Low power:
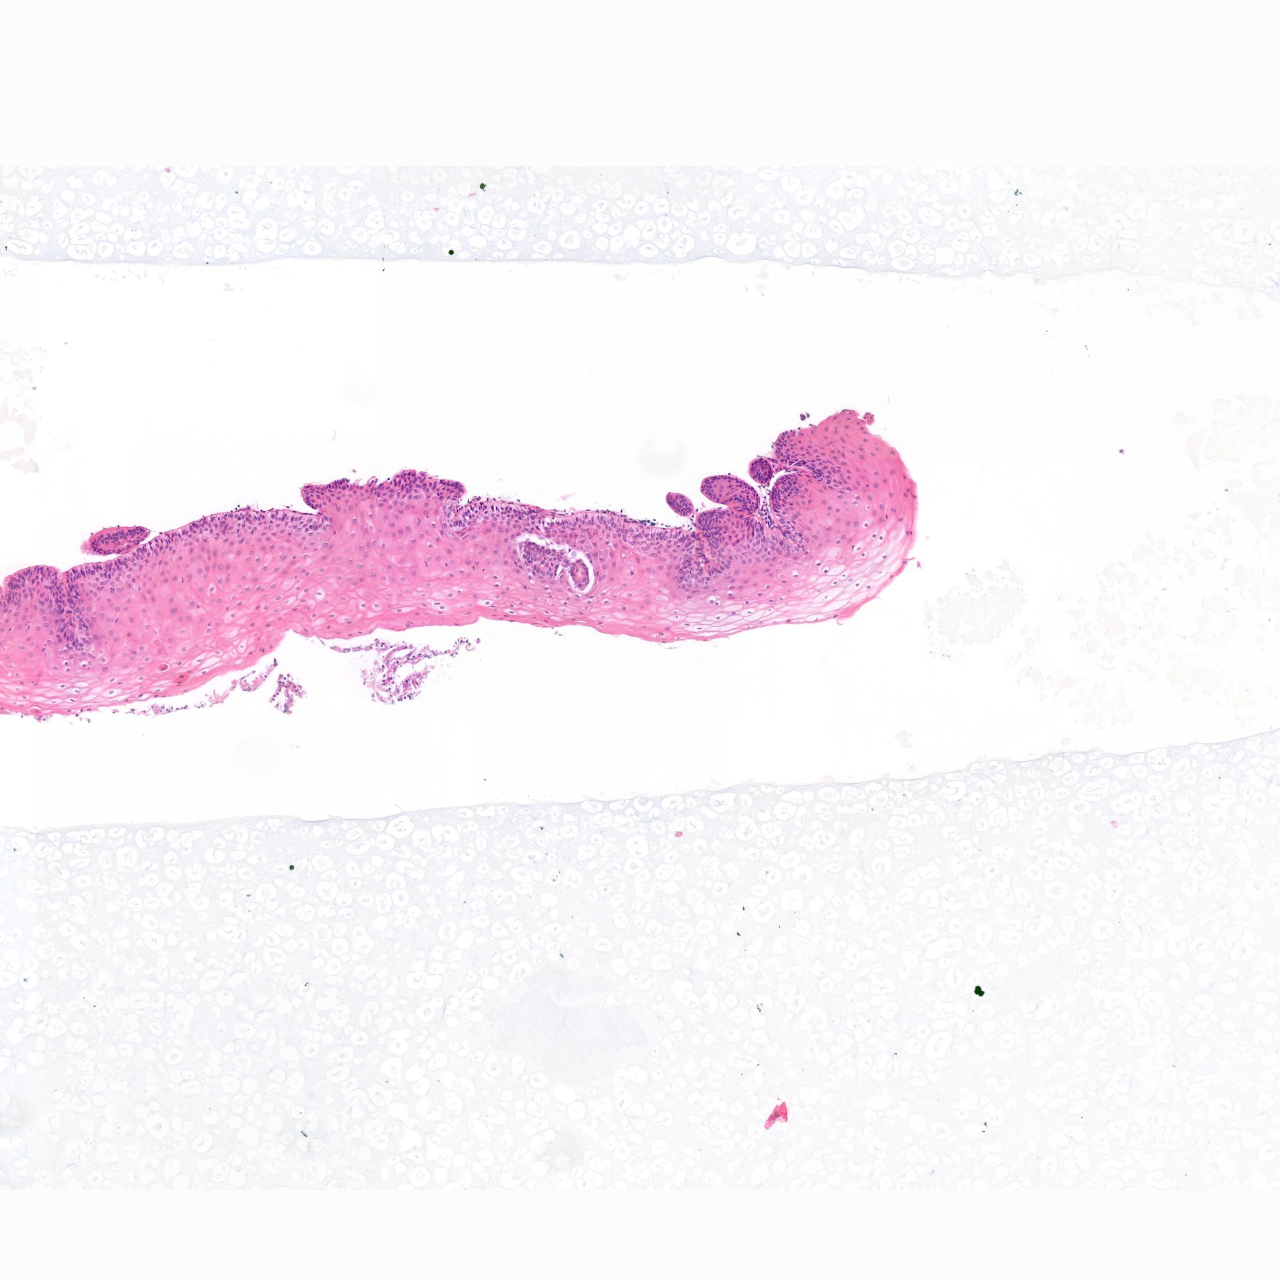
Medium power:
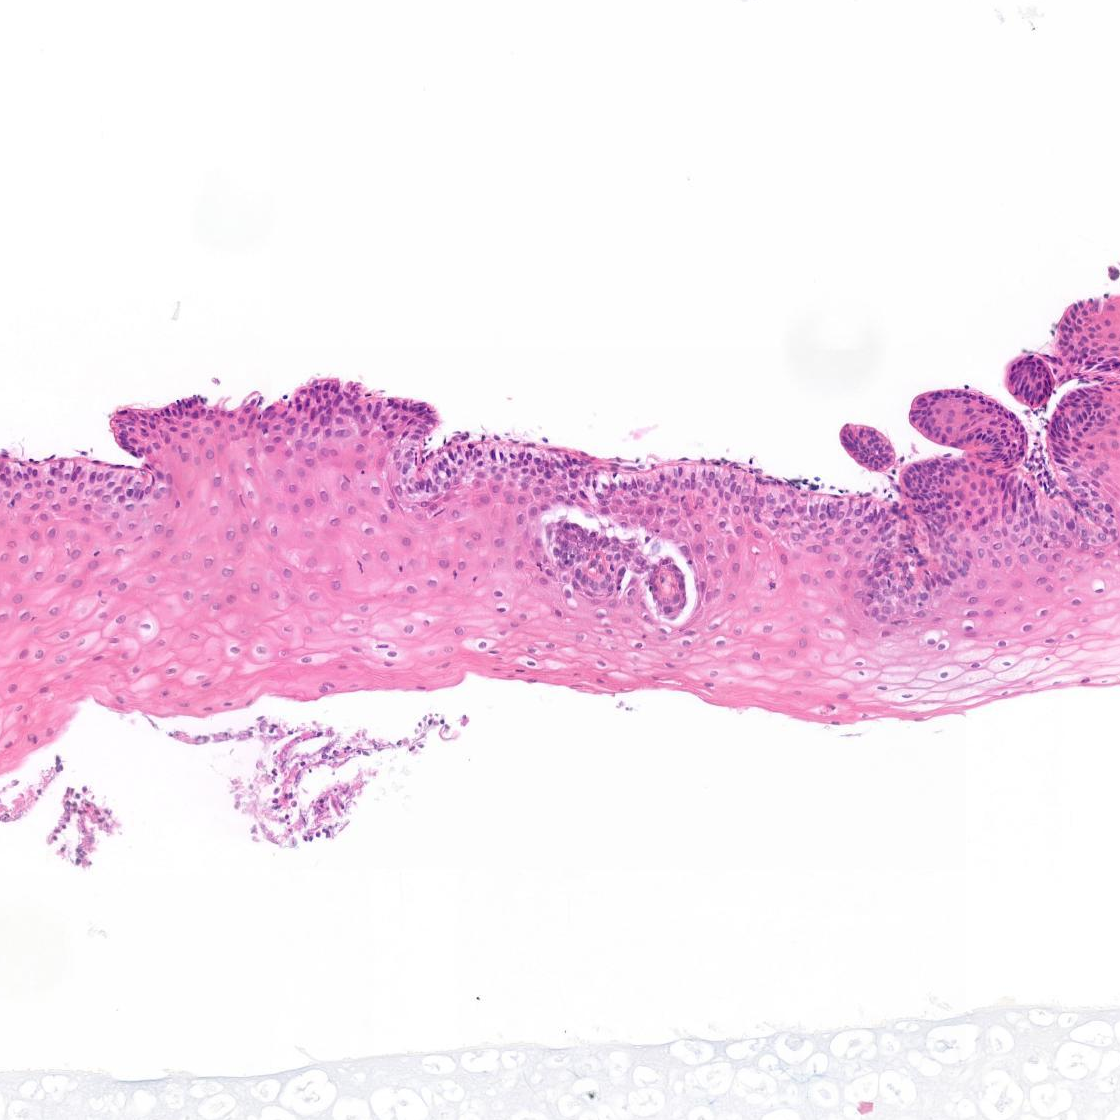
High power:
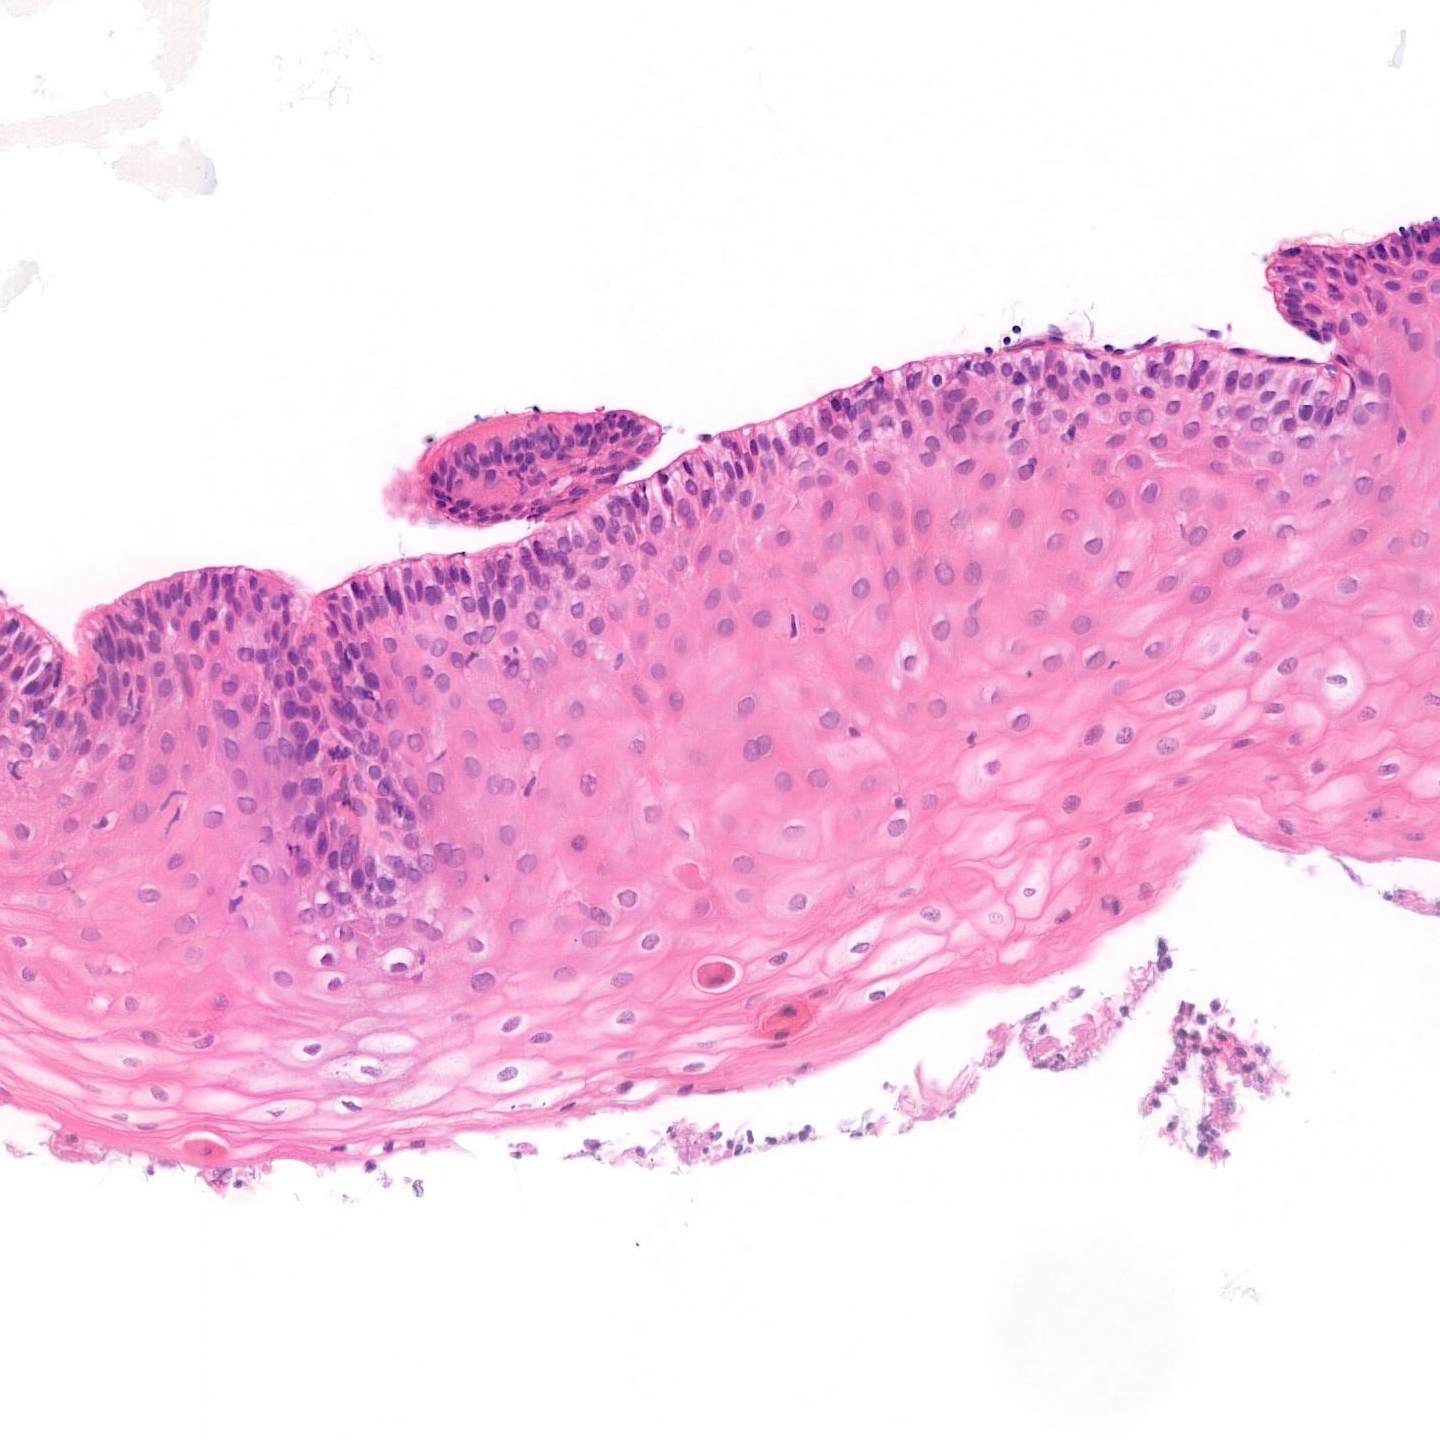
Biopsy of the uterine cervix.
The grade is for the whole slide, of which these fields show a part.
Slide grade: benign (normal or subnormal).